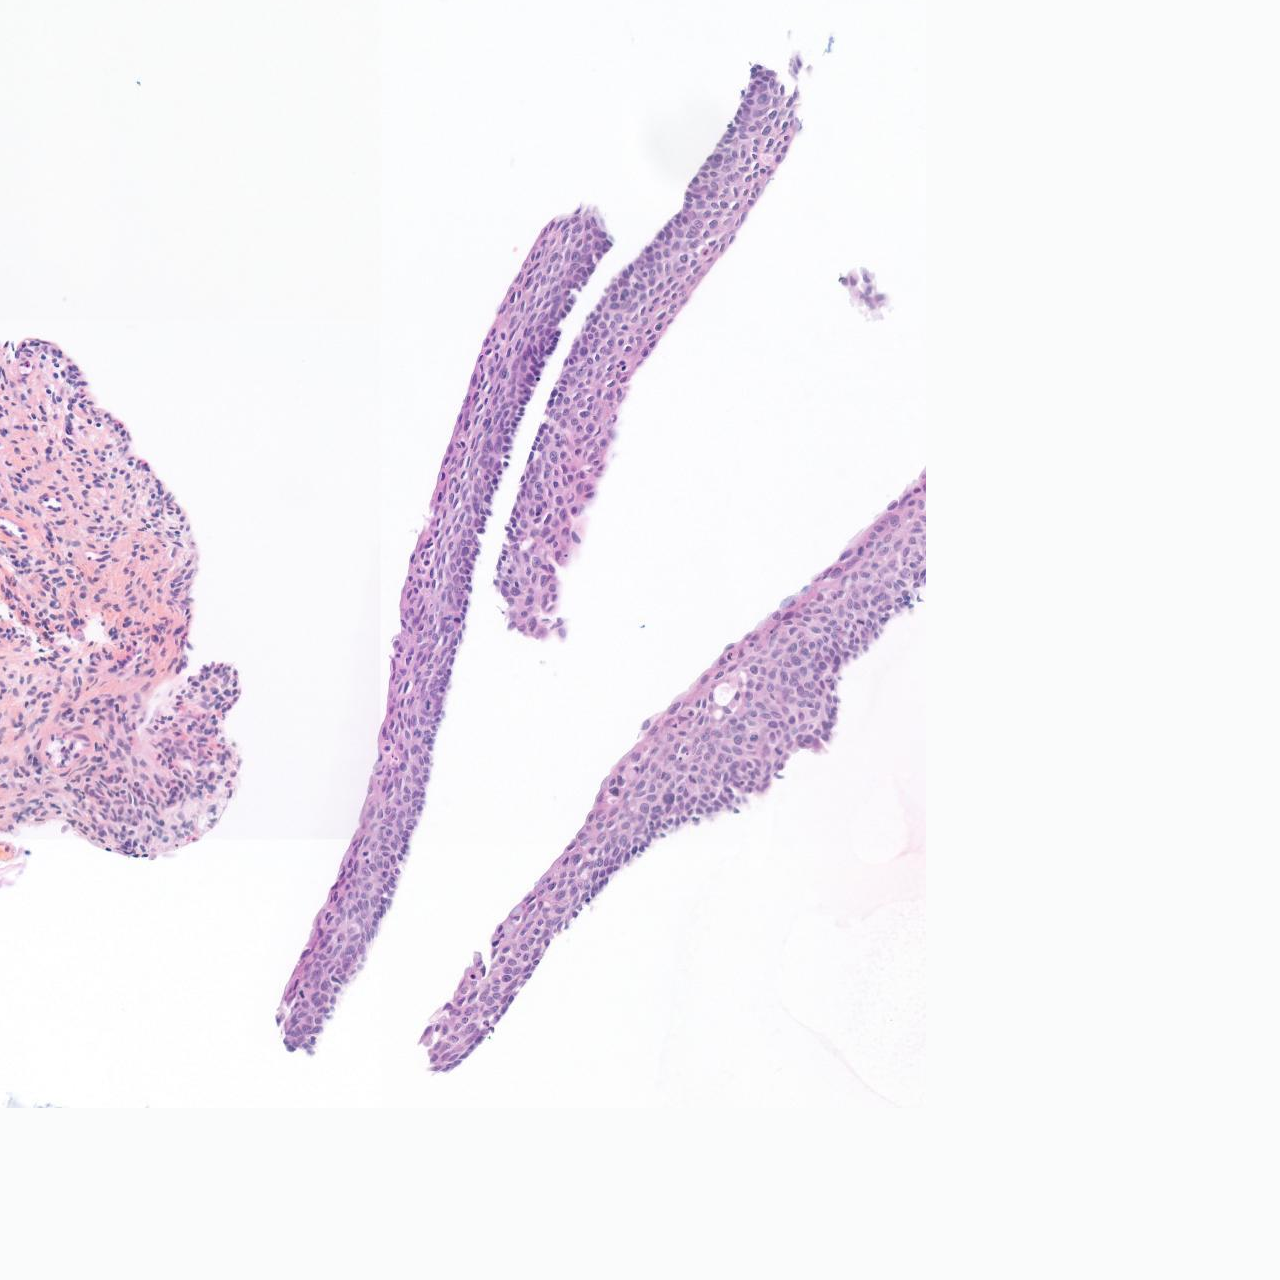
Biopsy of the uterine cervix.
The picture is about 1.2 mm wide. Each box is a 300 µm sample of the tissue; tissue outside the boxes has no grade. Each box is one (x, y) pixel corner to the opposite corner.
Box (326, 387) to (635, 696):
High-grade squamous intraepithelial lesion.
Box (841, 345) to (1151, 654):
High-grade squamous intraepithelial lesion.
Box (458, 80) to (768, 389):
High-grade squamous intraepithelial lesion.
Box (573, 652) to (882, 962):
High-grade squamous intraepithelial lesion.
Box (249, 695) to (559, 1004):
High-grade squamous intraepithelial lesion.